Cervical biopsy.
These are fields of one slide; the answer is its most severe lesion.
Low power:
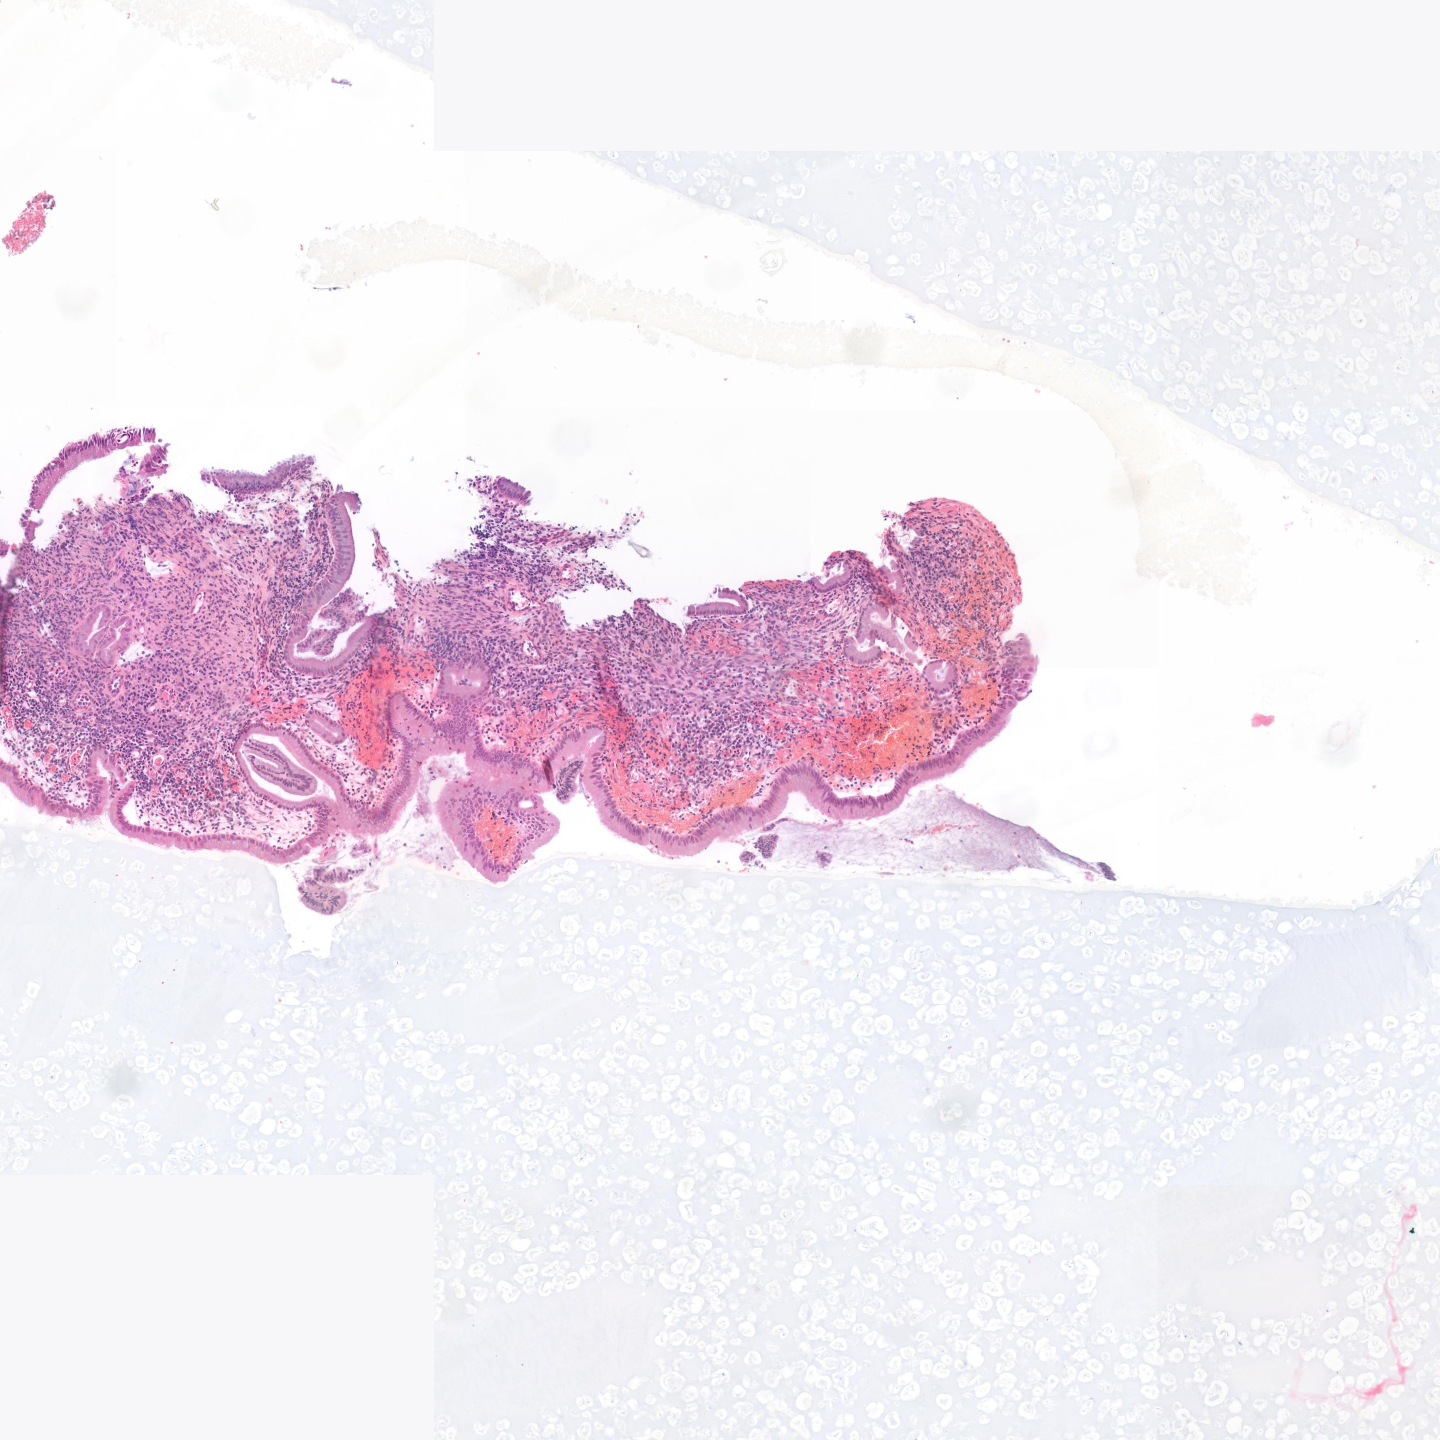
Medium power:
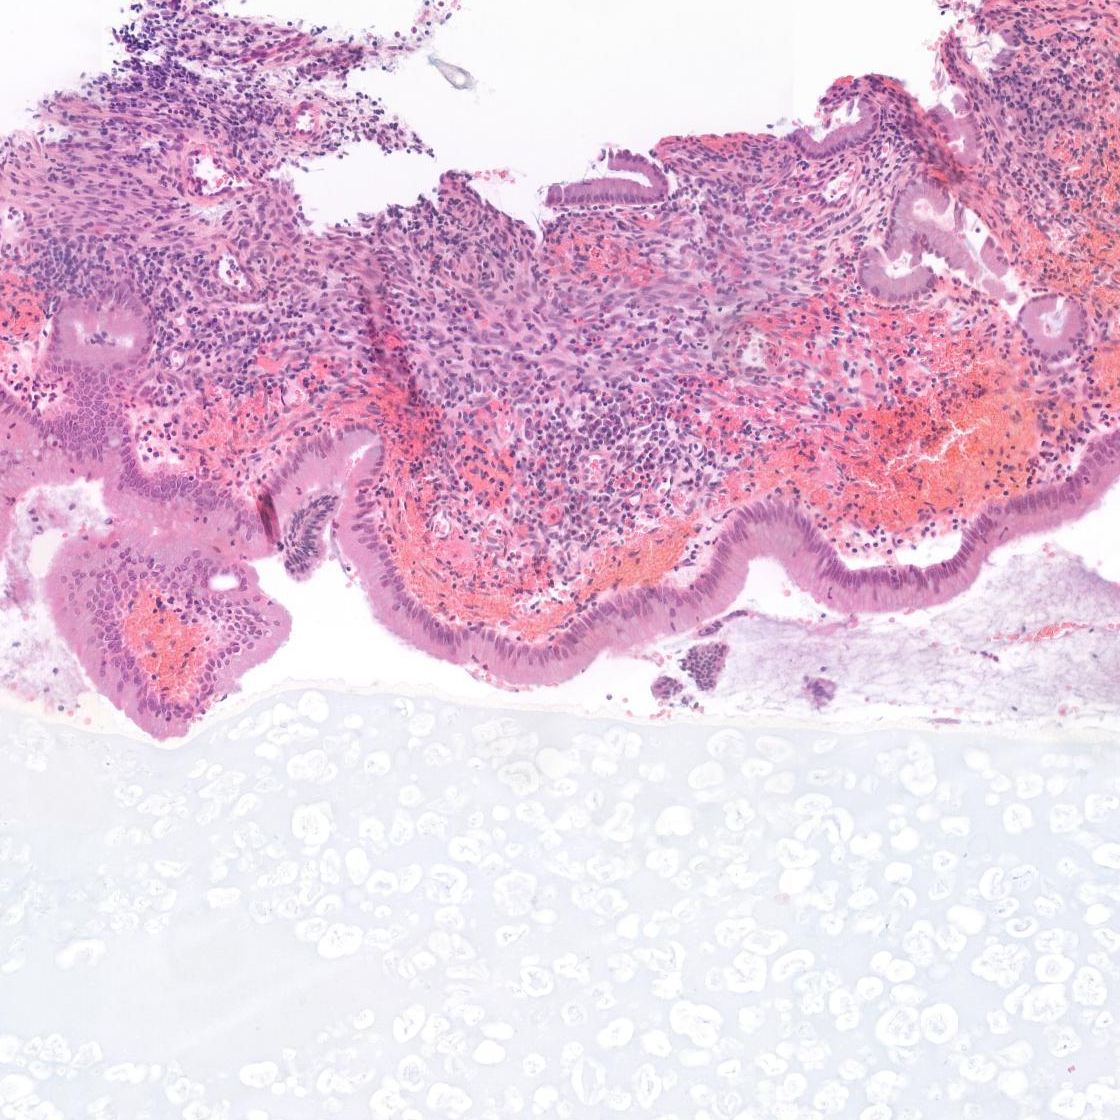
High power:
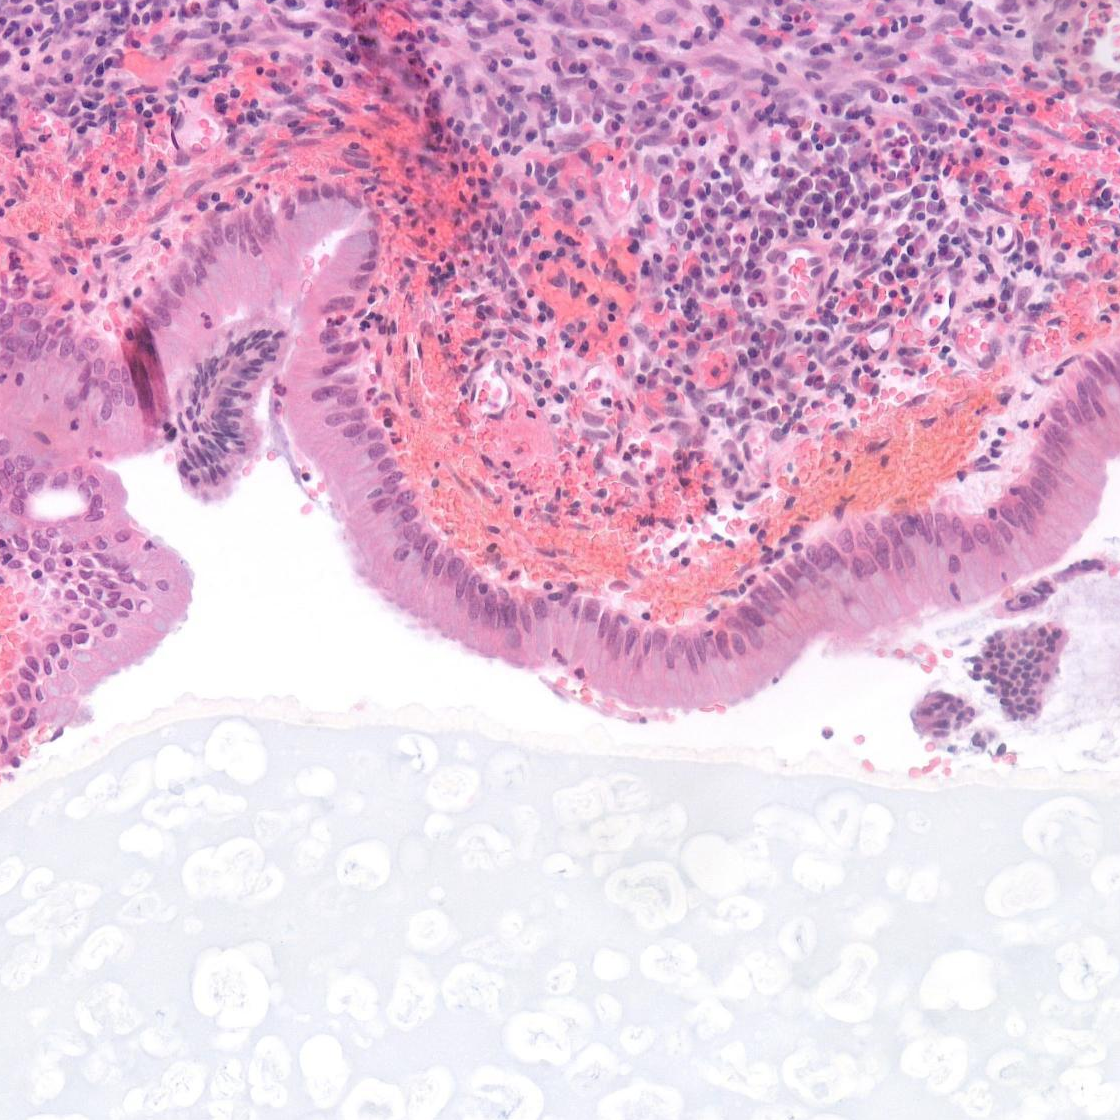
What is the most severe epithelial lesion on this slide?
Benign.